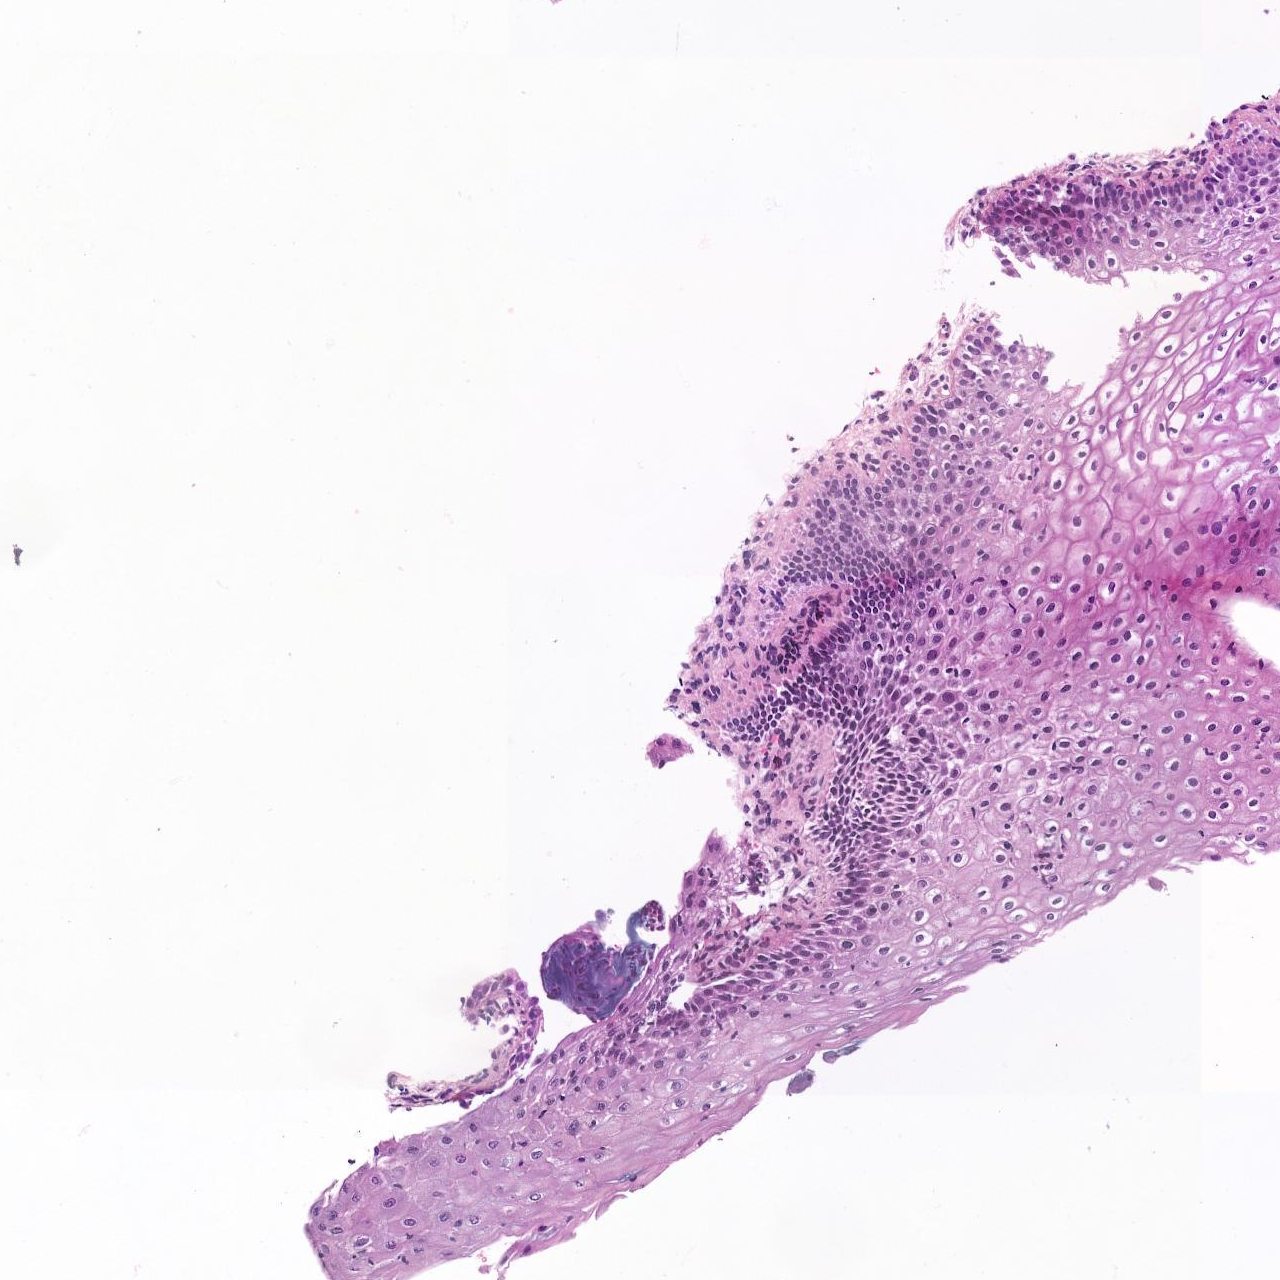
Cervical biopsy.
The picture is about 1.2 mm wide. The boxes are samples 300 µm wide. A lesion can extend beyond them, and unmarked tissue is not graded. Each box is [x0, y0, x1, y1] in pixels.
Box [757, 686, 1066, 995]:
Benign (normal or subnormal).